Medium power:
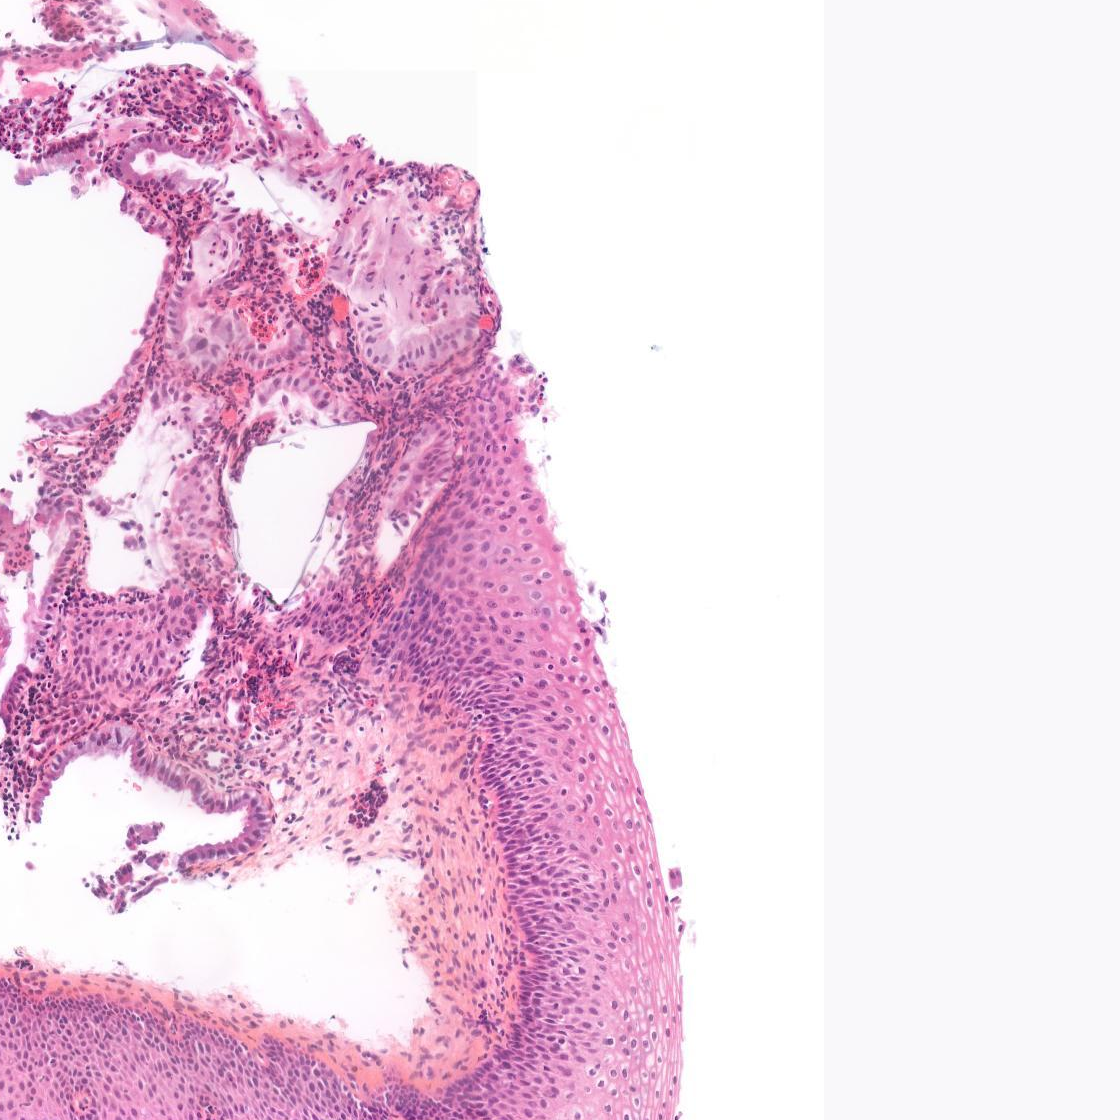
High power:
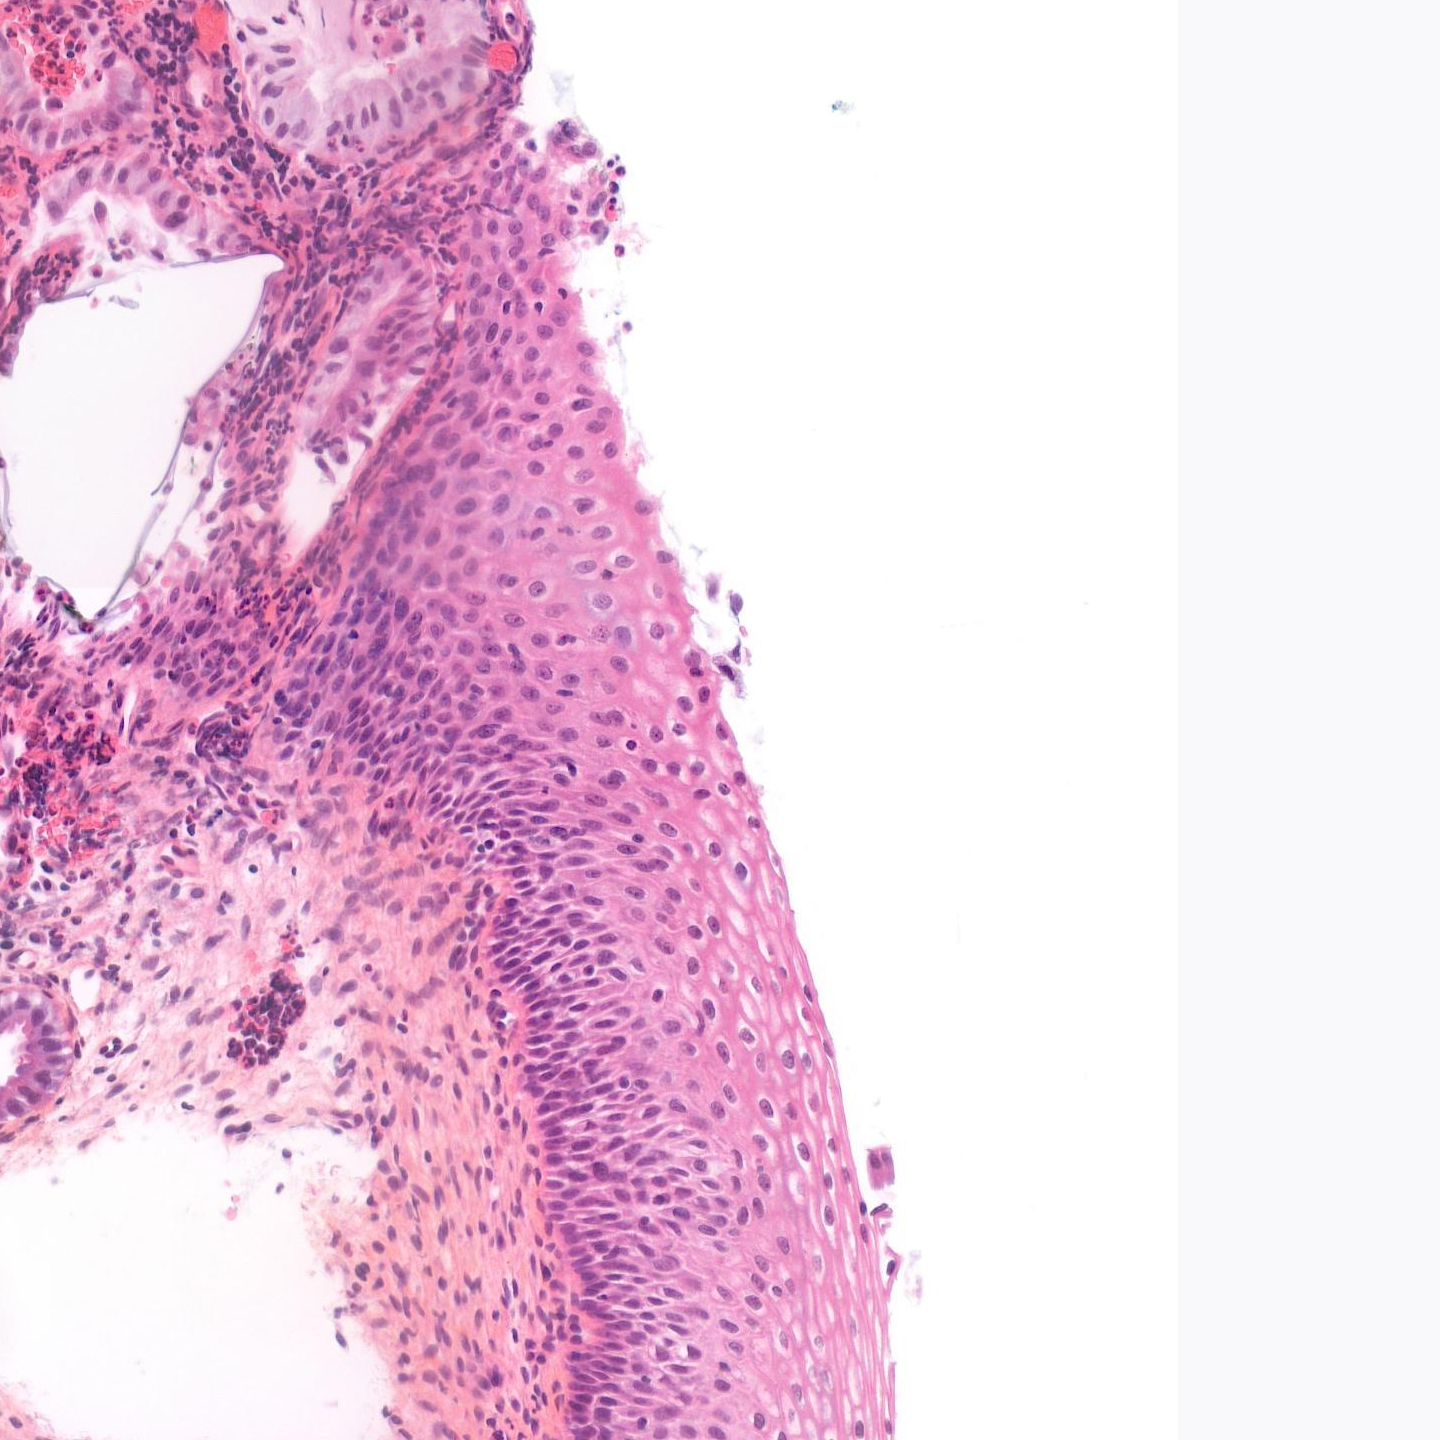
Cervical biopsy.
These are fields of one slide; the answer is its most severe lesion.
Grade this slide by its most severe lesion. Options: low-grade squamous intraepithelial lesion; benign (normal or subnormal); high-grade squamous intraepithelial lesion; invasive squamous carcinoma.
Low-grade squamous intraepithelial lesion.